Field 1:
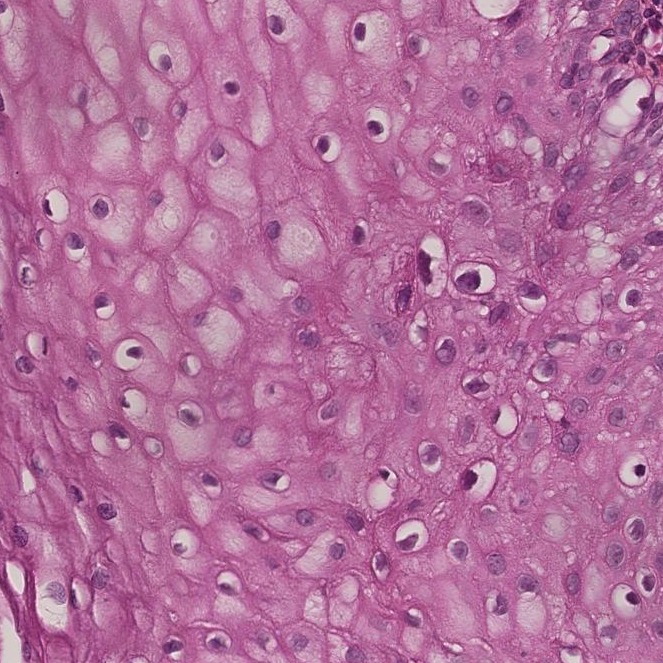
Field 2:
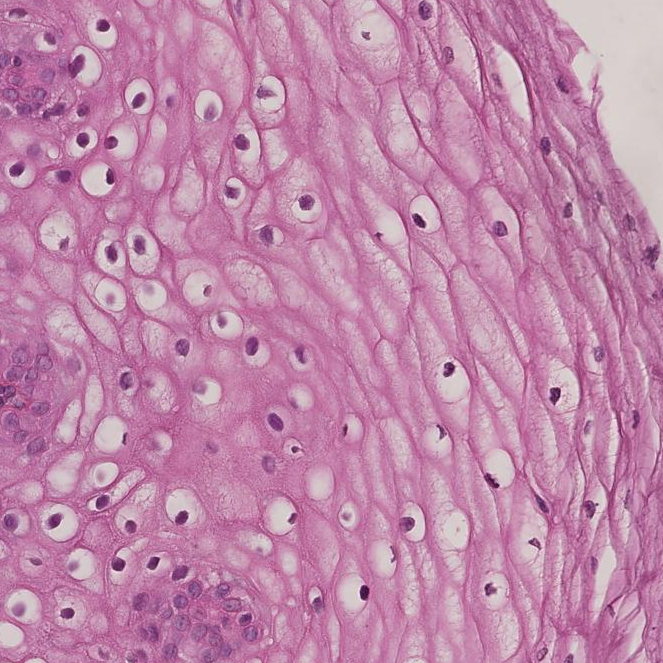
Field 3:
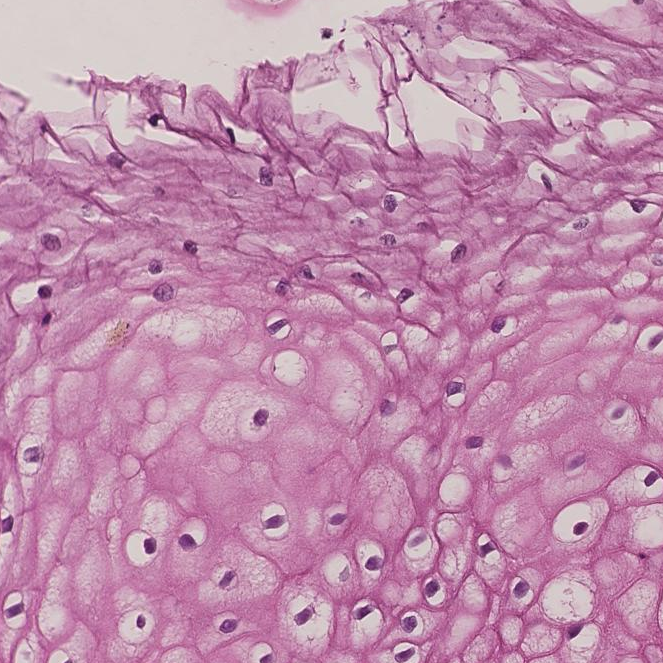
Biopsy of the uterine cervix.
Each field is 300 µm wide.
Field 1: benign (normal or subnormal).
Field 2: benign (normal or subnormal).
Field 3: benign (normal or subnormal).